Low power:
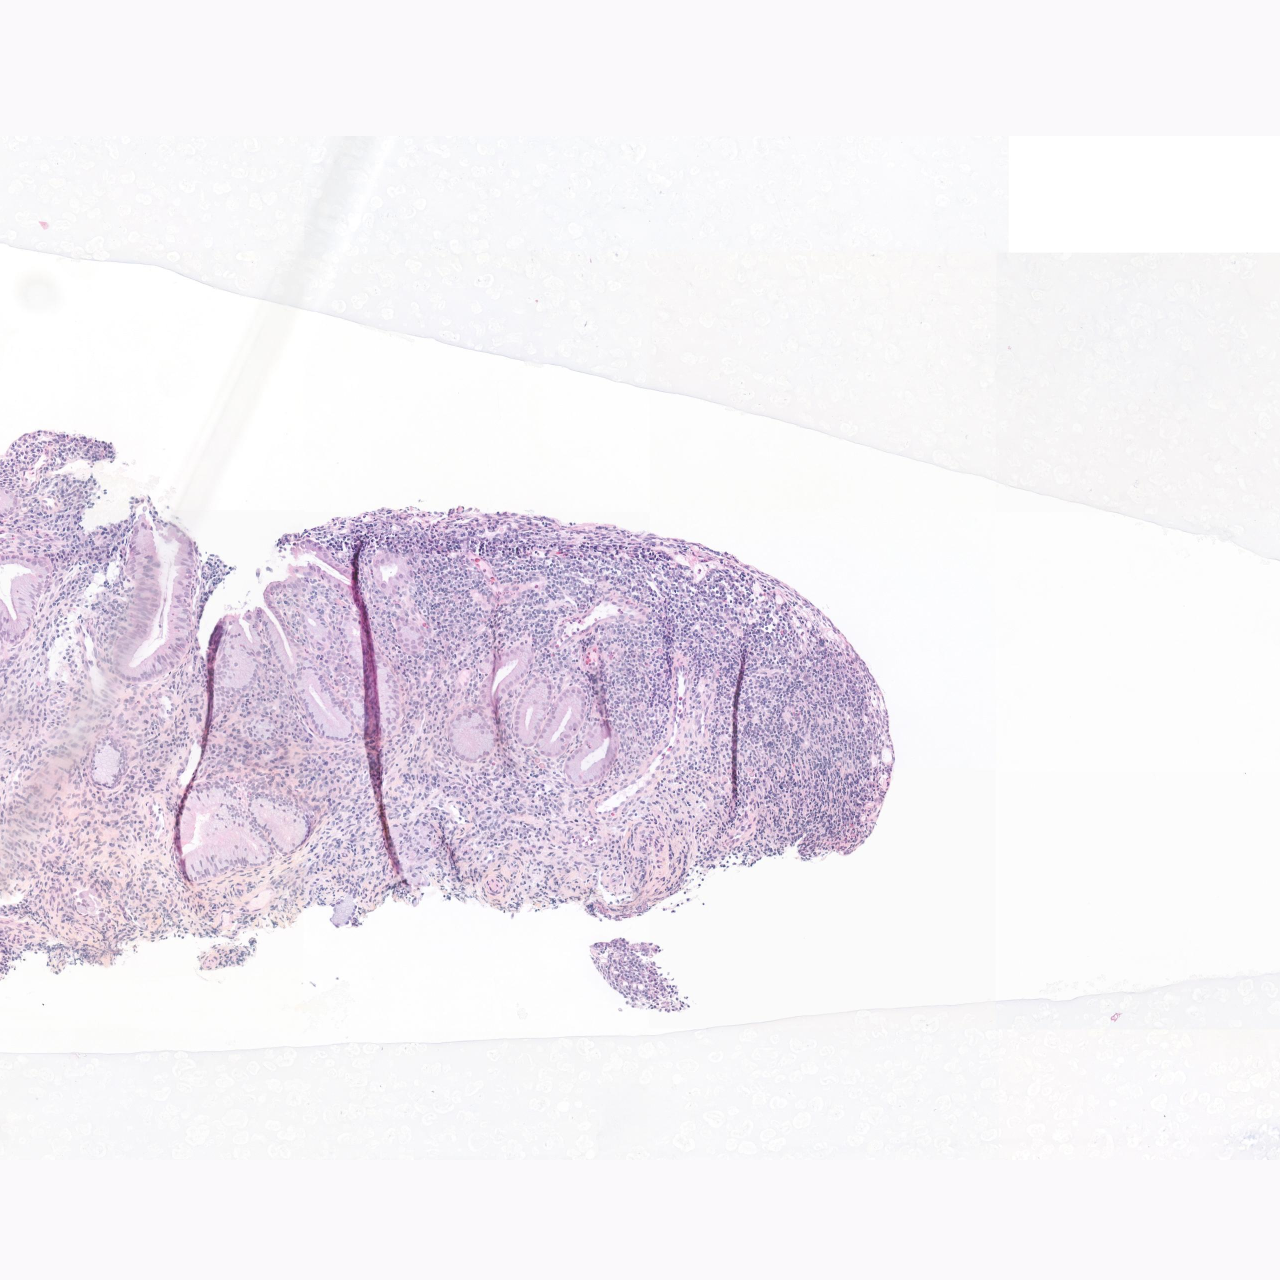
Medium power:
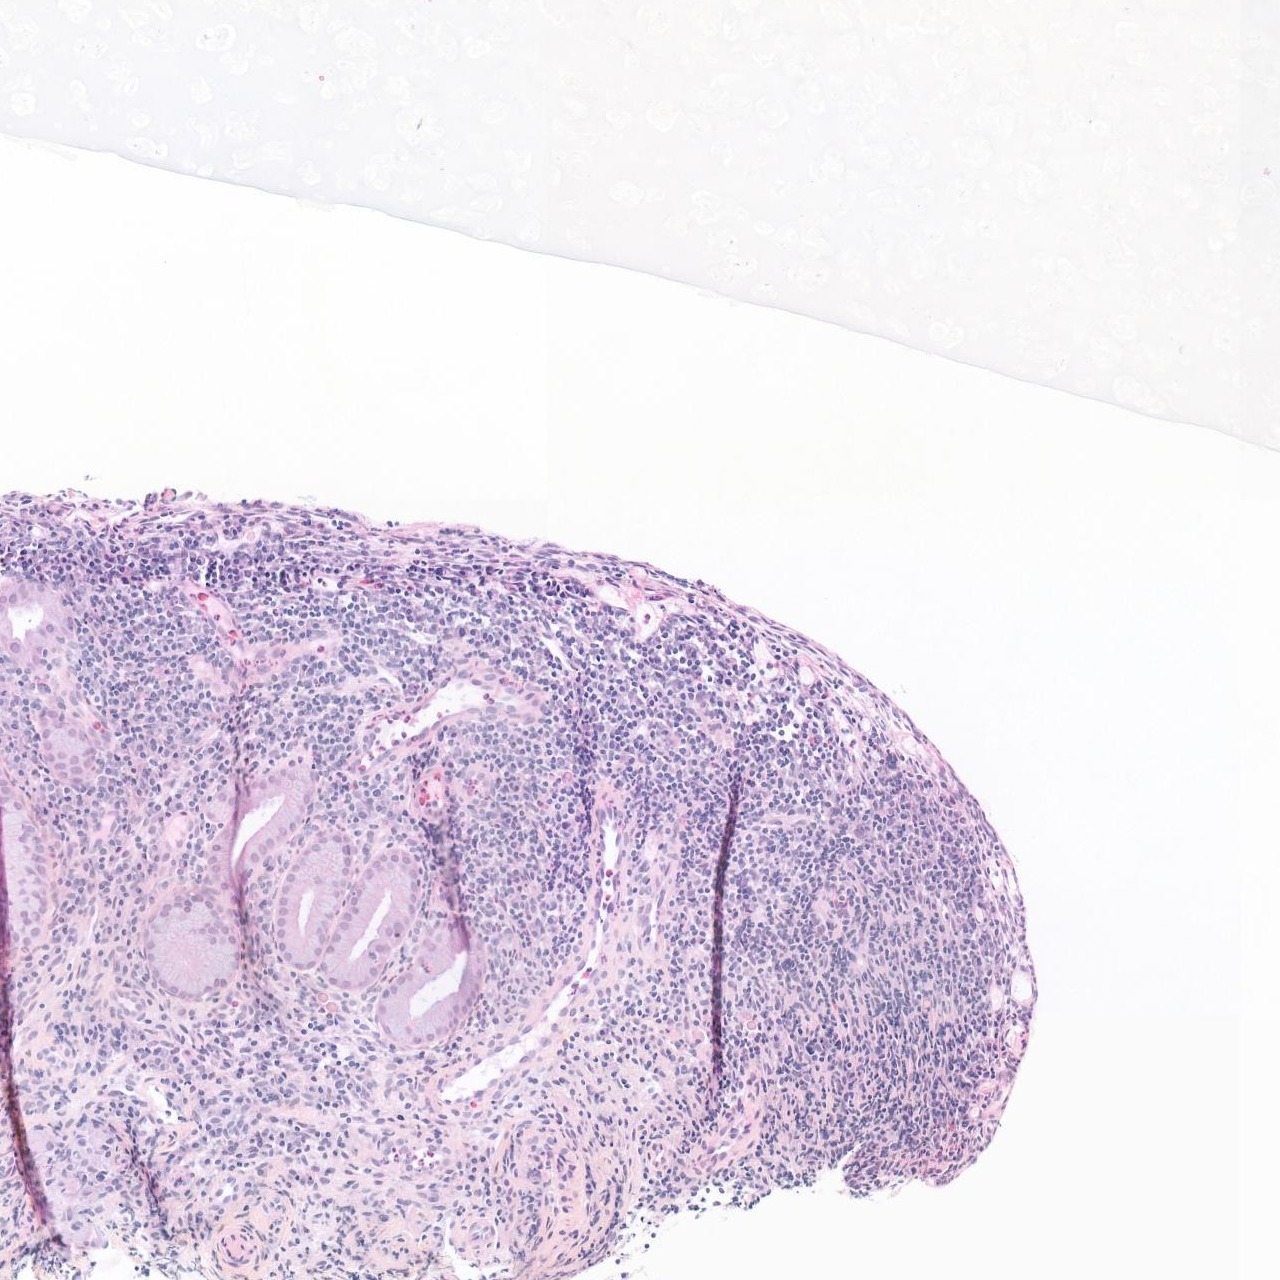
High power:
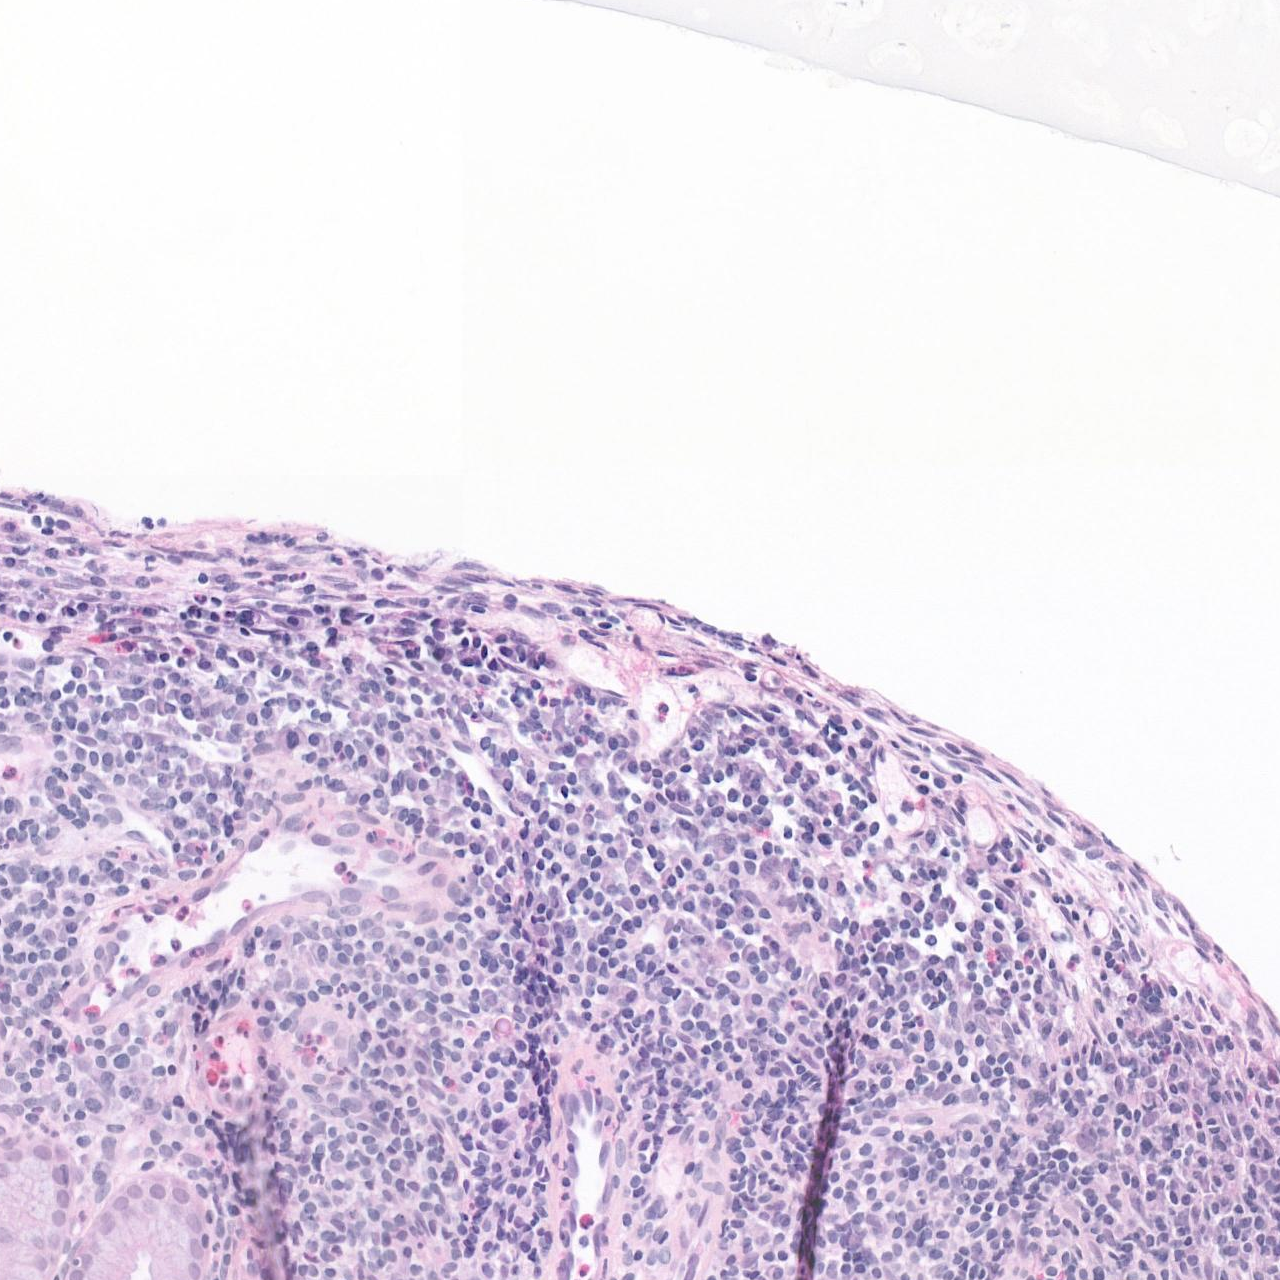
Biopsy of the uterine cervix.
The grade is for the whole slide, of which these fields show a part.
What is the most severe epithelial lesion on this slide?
Slide grade: benign (normal or subnormal).